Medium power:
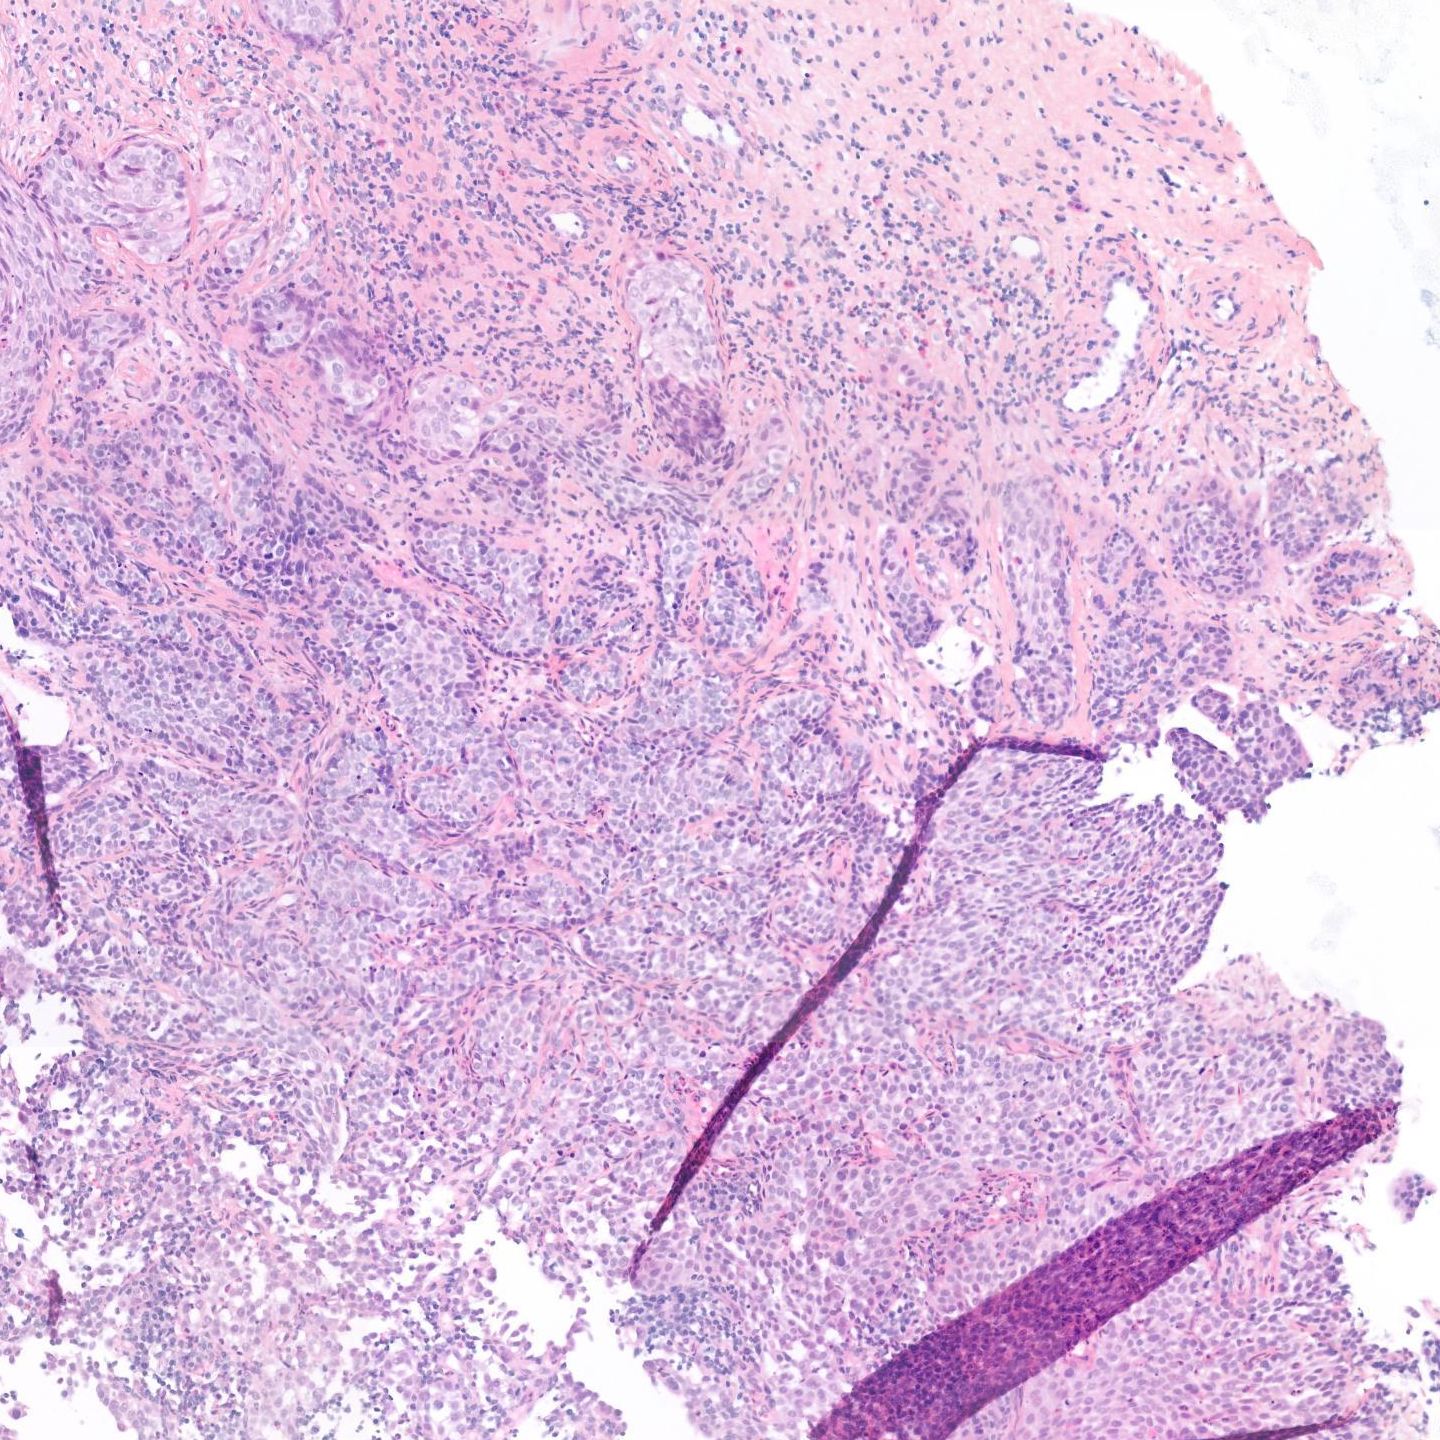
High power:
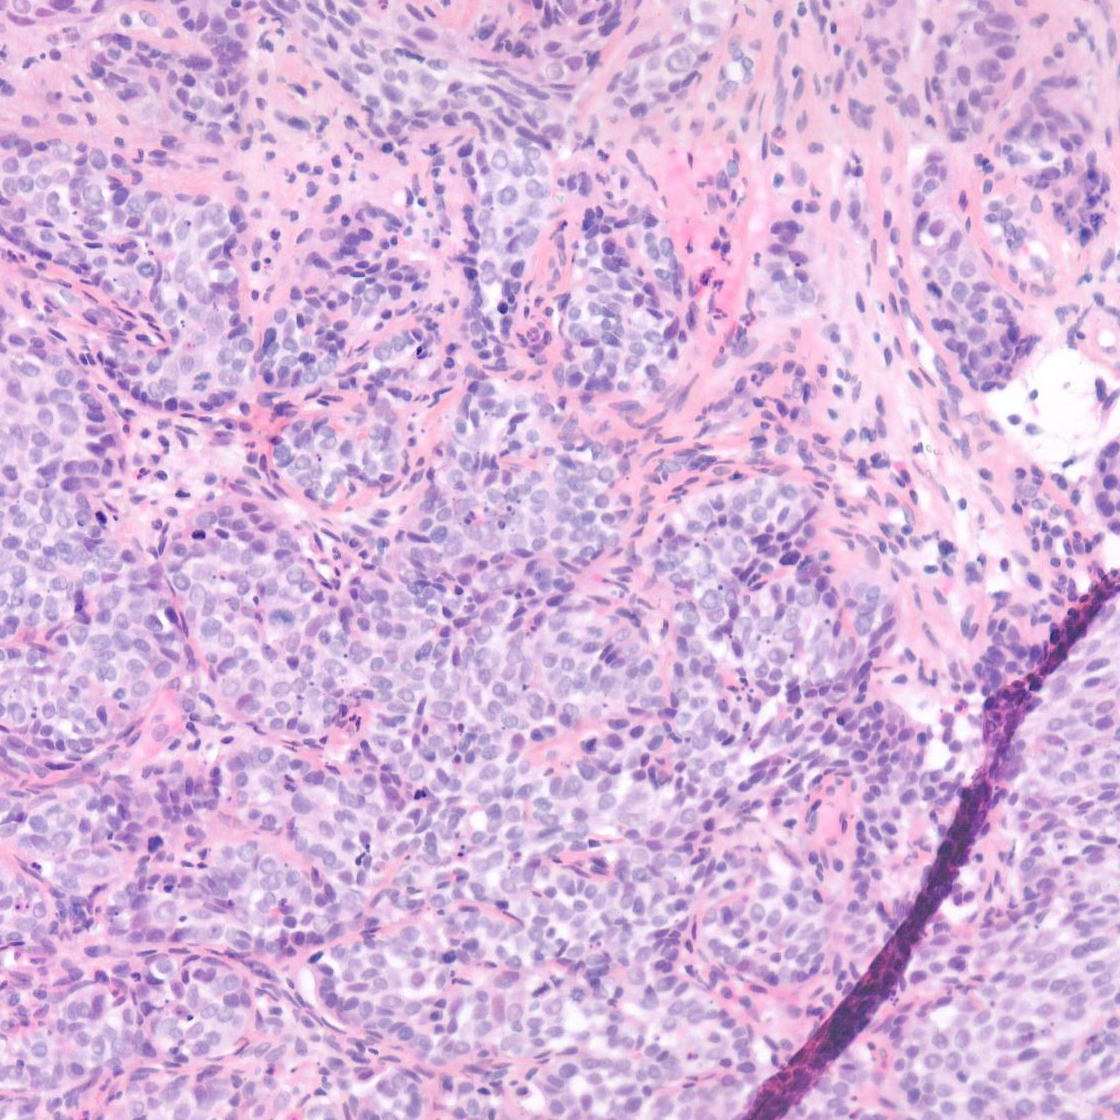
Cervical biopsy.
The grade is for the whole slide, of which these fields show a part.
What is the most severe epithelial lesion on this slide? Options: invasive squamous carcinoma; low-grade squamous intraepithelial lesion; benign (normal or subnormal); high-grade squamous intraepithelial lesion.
Invasive squamous carcinoma.